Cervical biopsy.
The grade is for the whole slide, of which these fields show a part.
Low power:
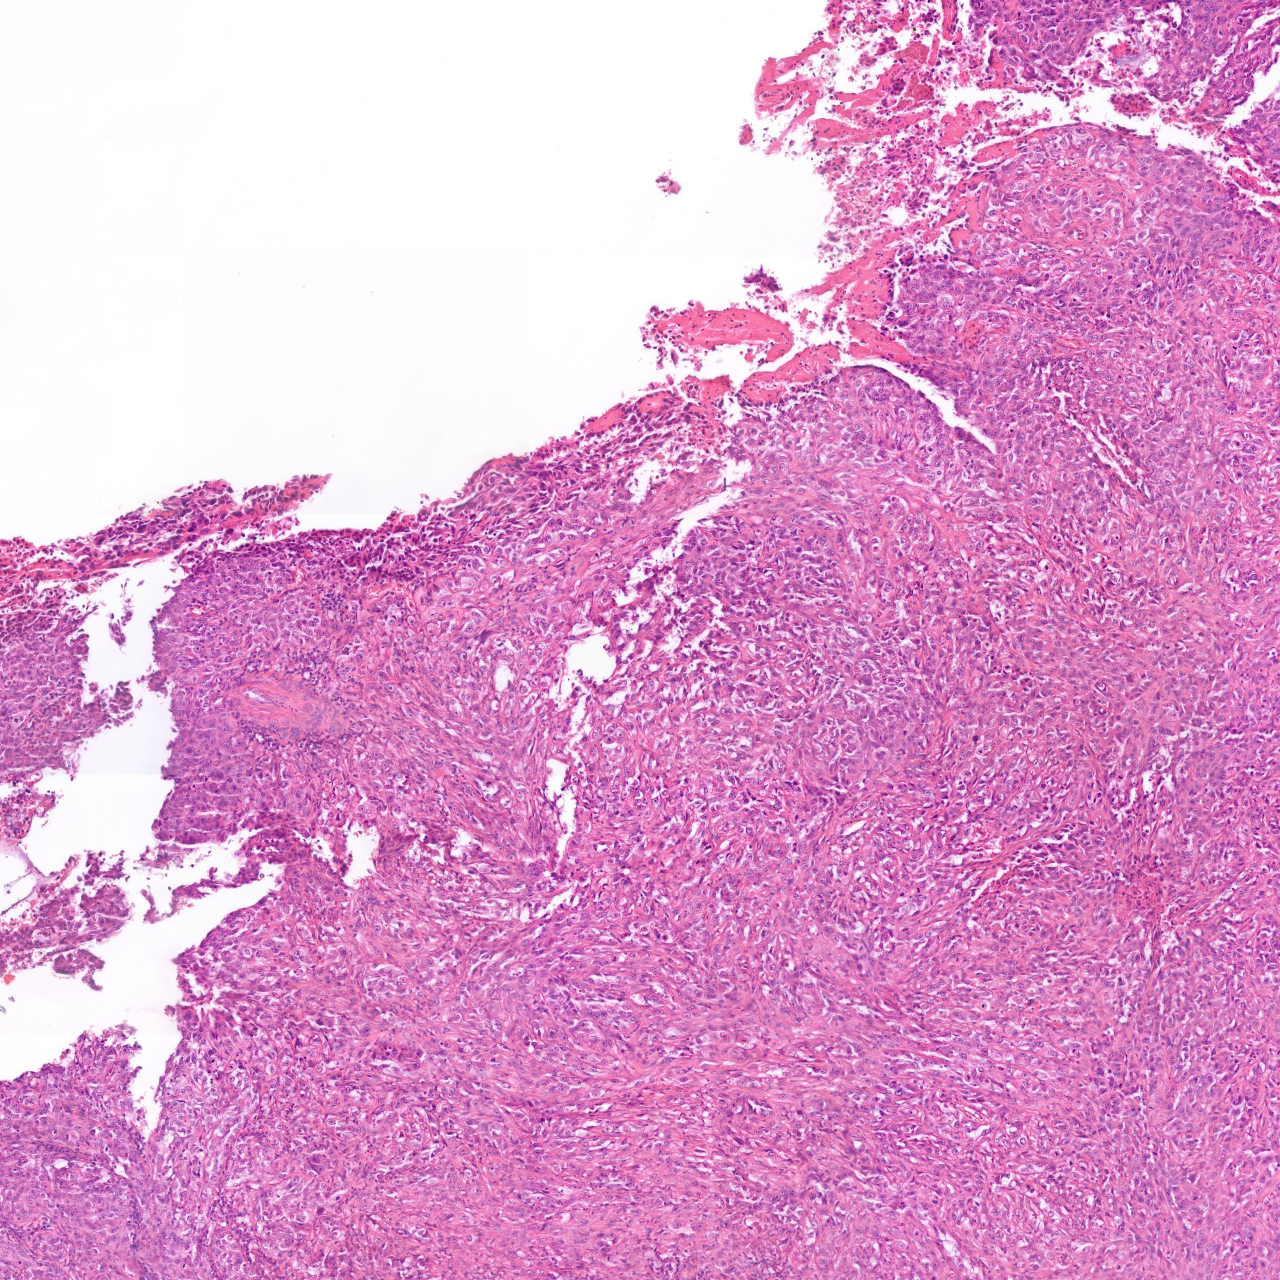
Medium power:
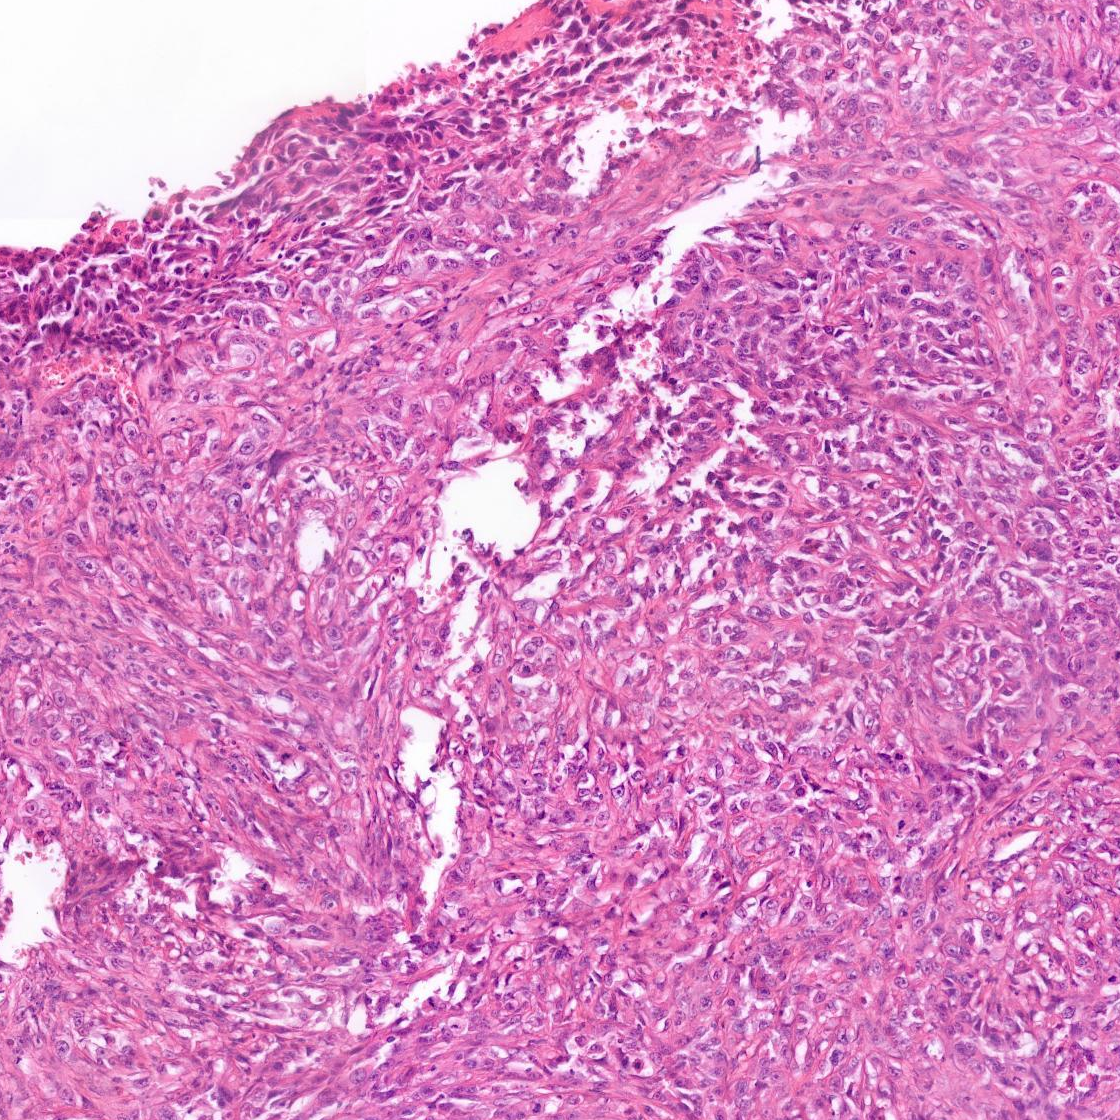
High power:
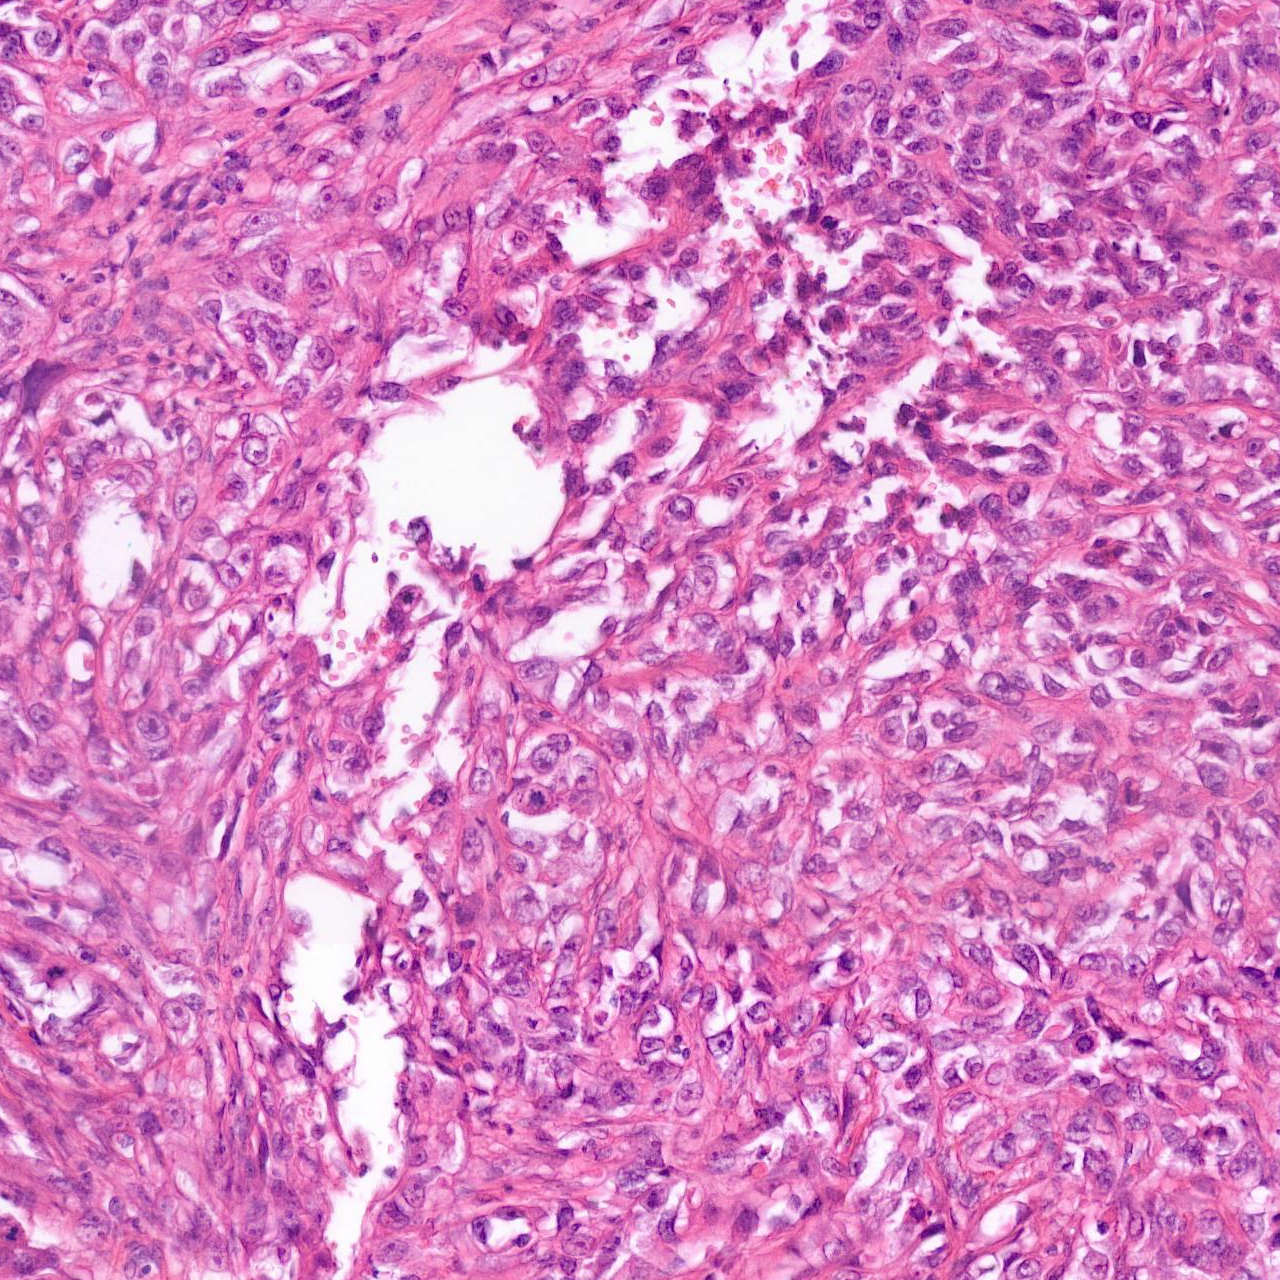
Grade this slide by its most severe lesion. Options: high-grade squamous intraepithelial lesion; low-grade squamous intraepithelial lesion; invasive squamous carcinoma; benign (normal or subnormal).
Invasive squamous carcinoma.